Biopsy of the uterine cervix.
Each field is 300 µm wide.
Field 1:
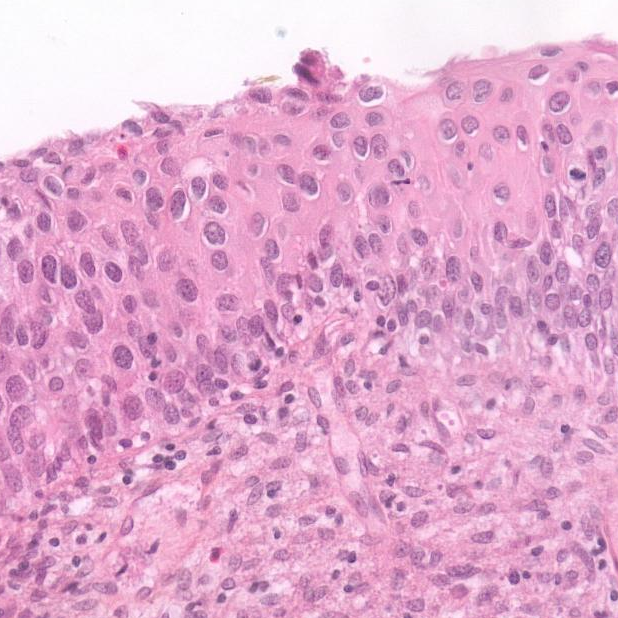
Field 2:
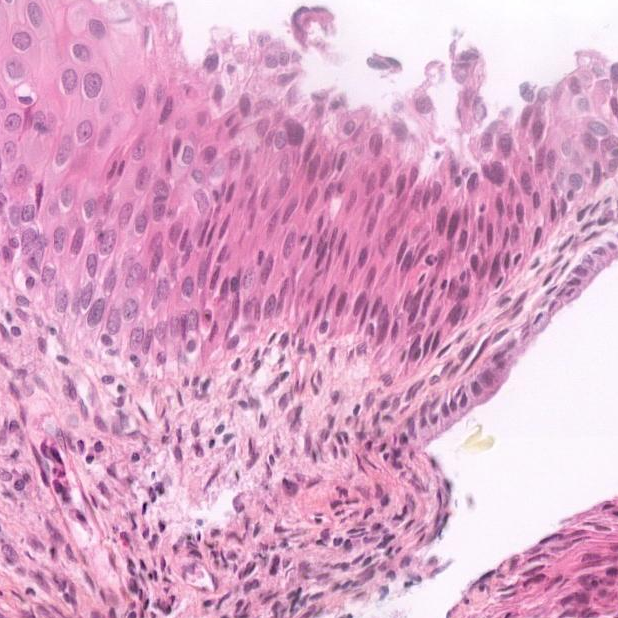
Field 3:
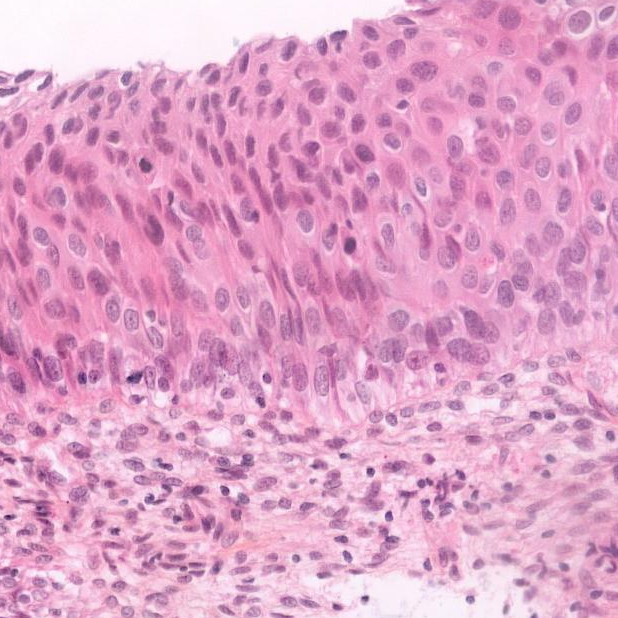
Field 1: HSIL (high-grade squamous intraepithelial lesion).
Field 2: HSIL (high-grade squamous intraepithelial lesion).
Field 3: HSIL (high-grade squamous intraepithelial lesion).